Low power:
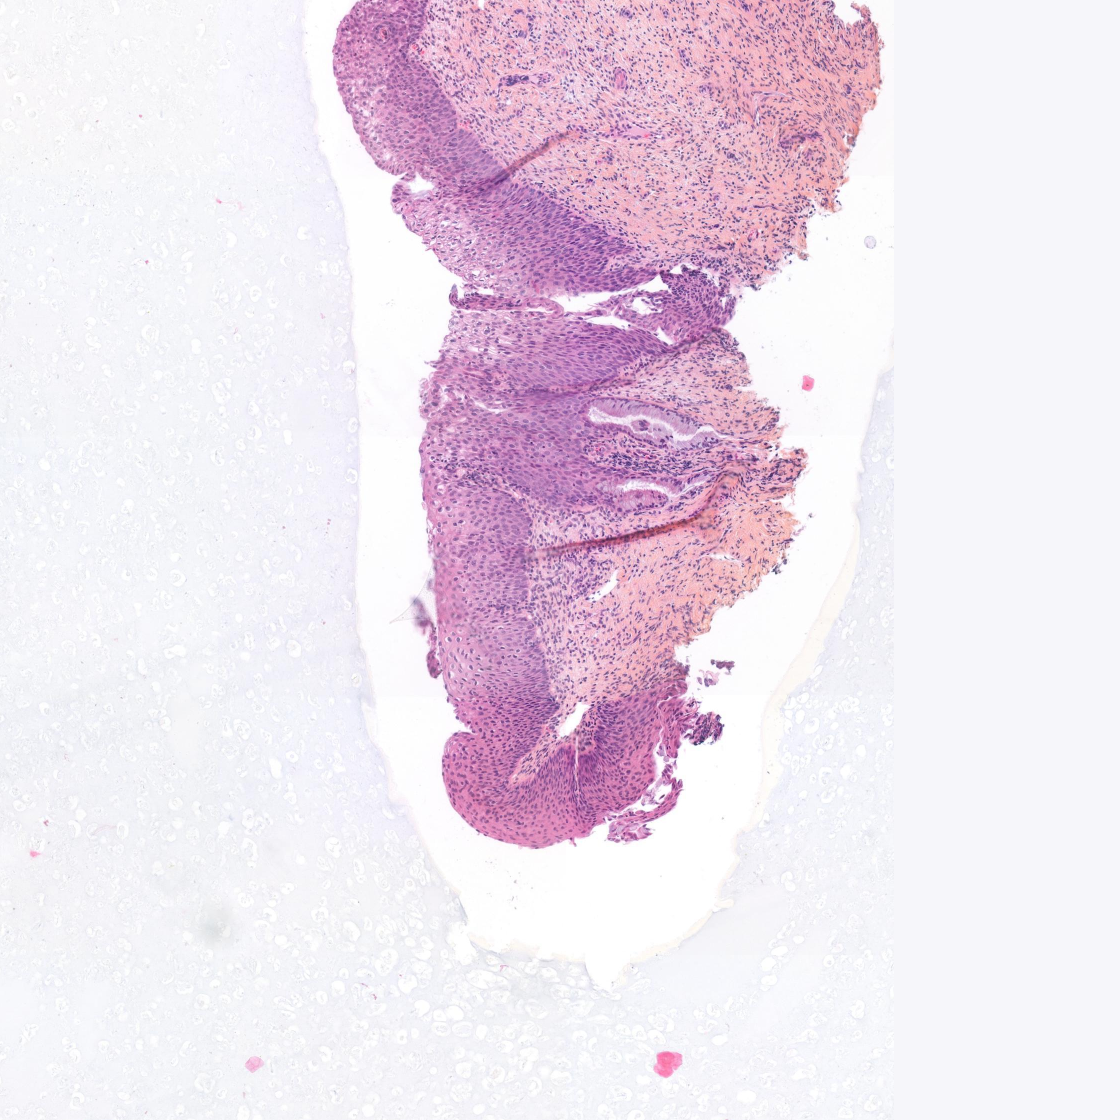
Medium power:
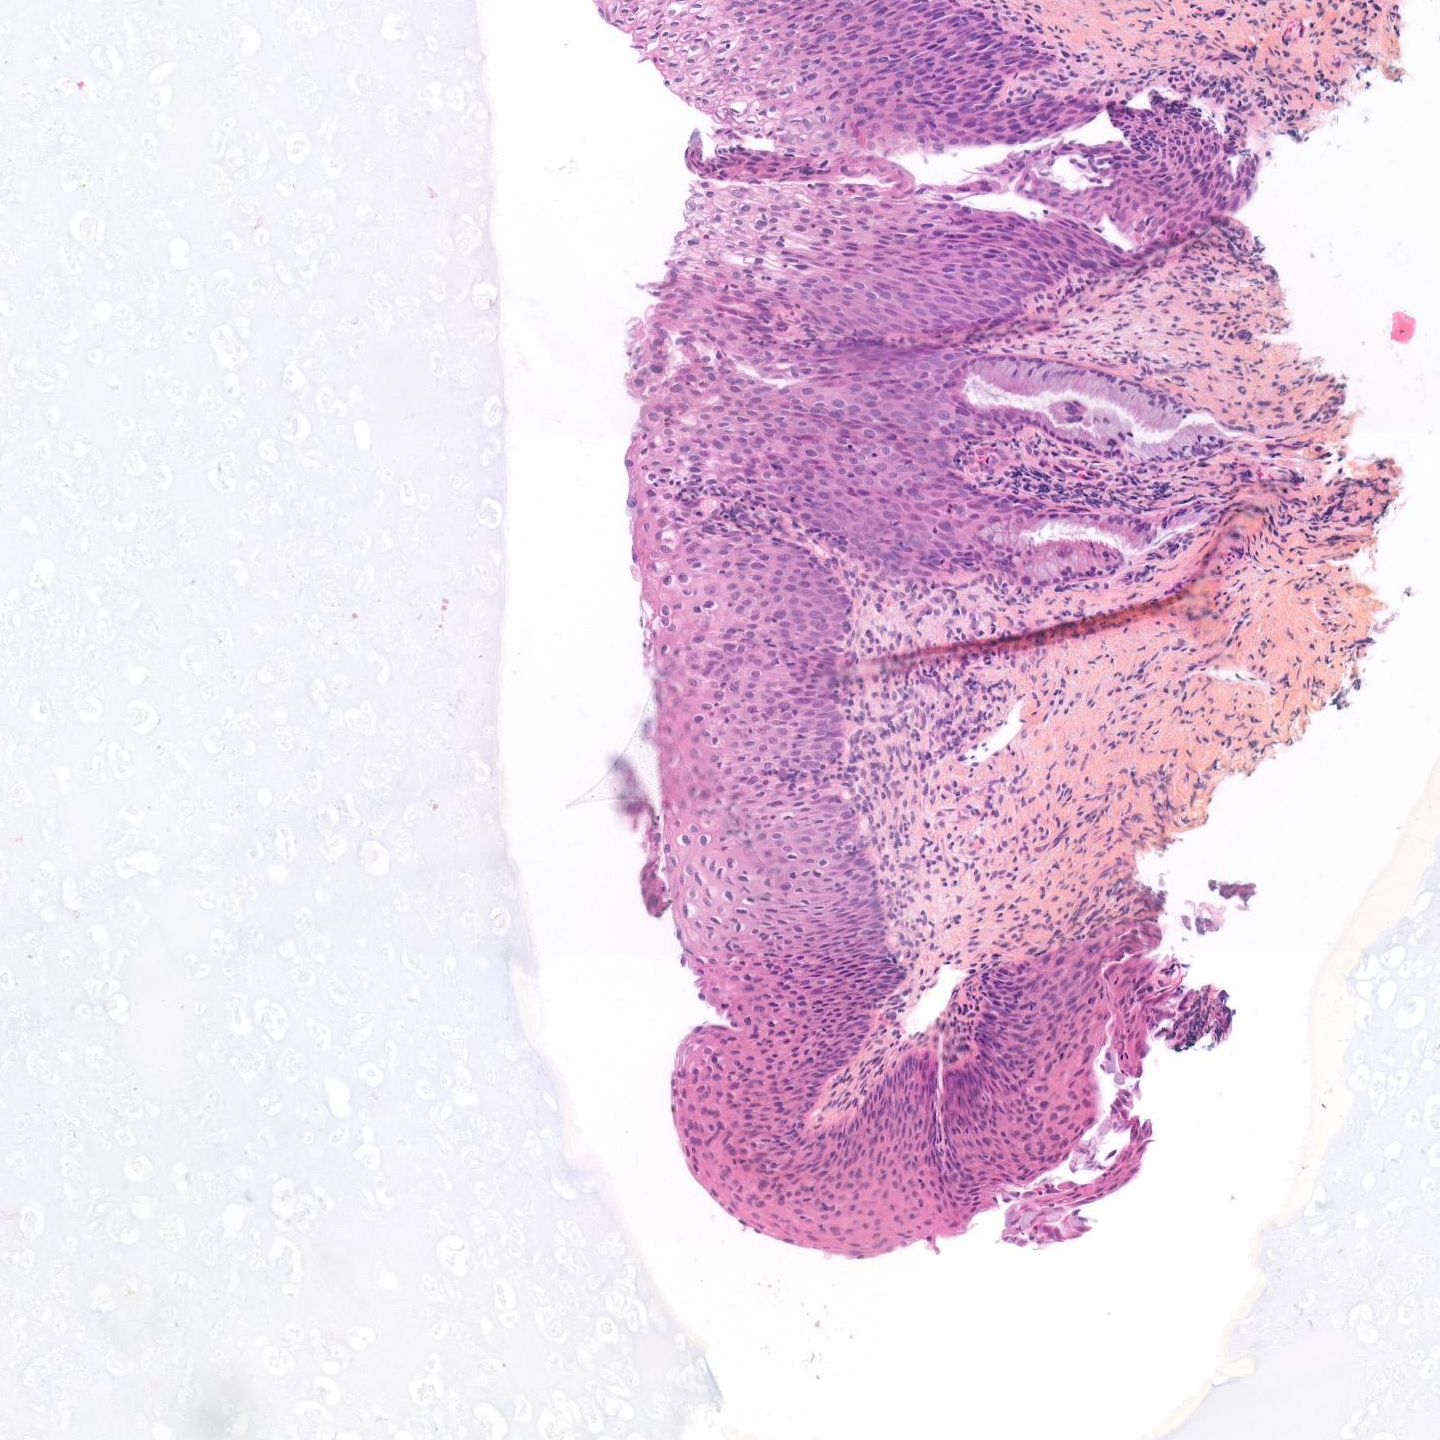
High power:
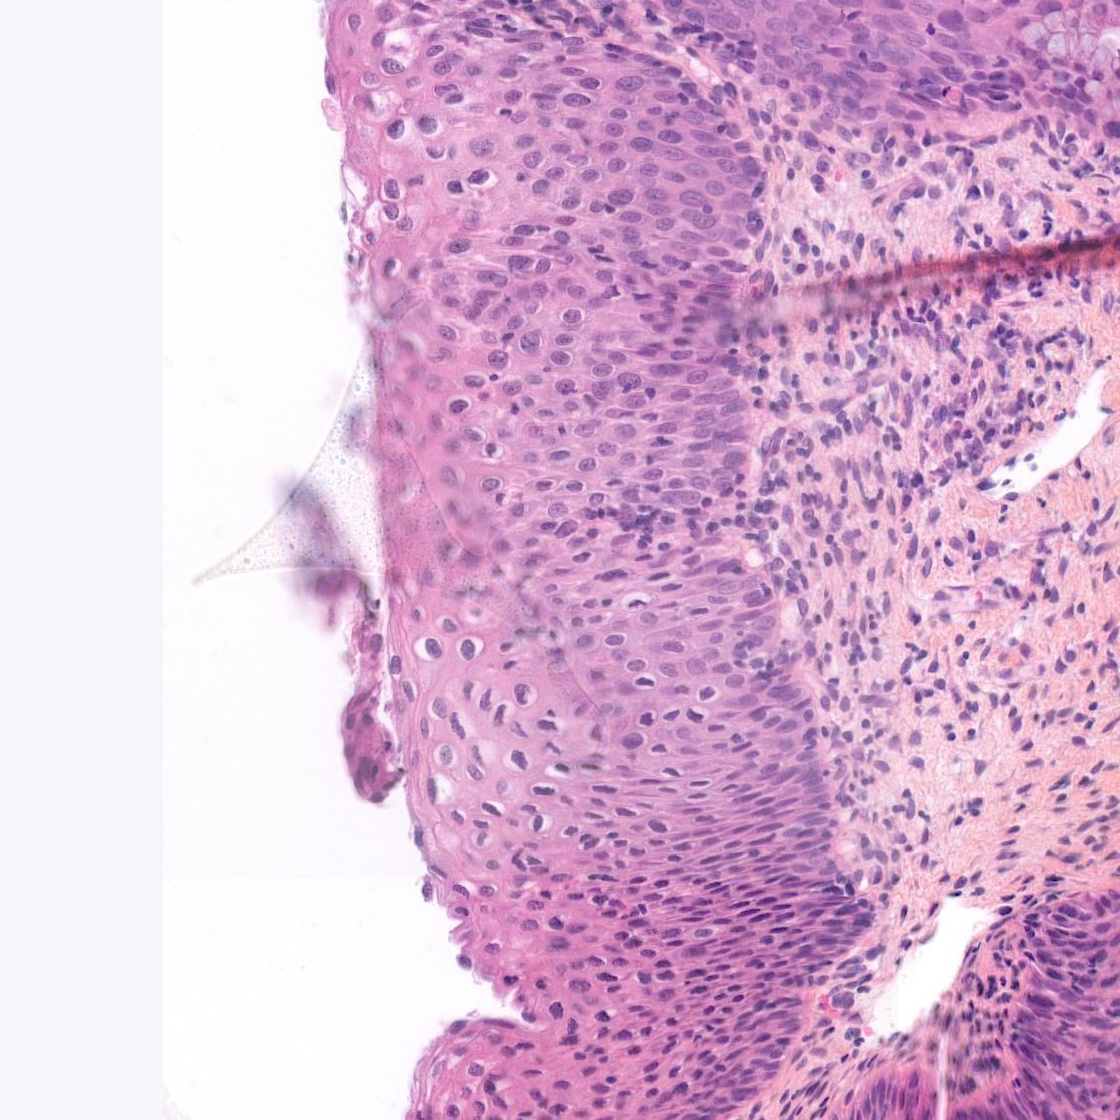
Biopsy of the uterine cervix.
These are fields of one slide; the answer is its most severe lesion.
Slide grade: low-grade squamous intraepithelial lesion.